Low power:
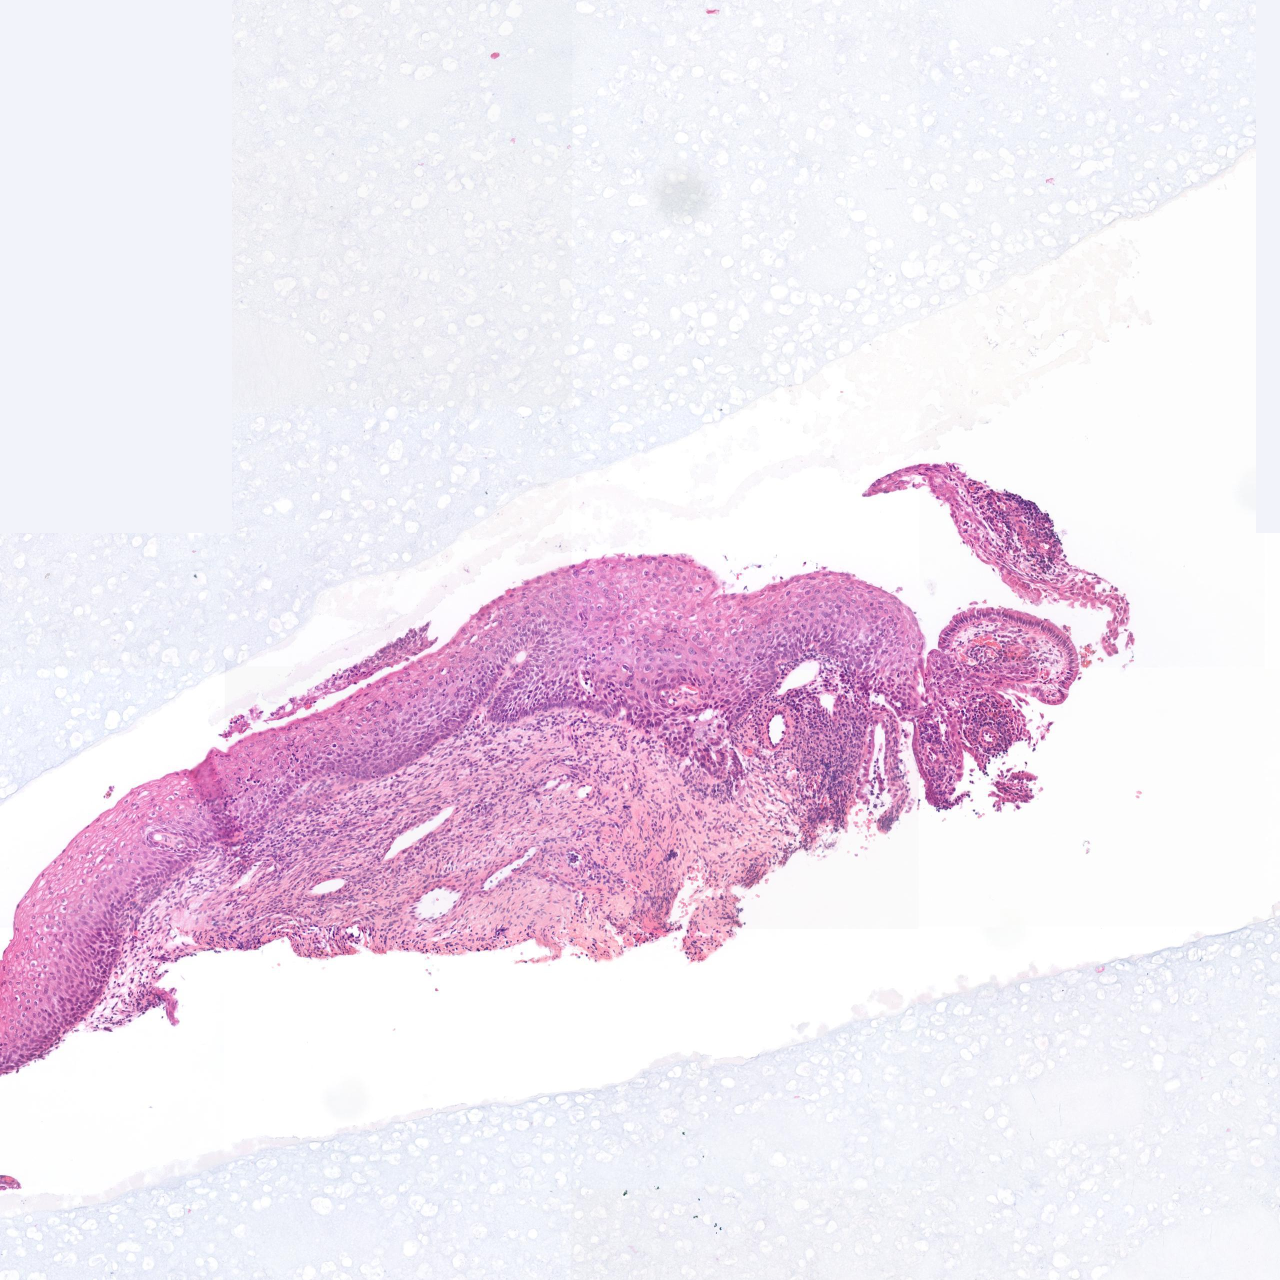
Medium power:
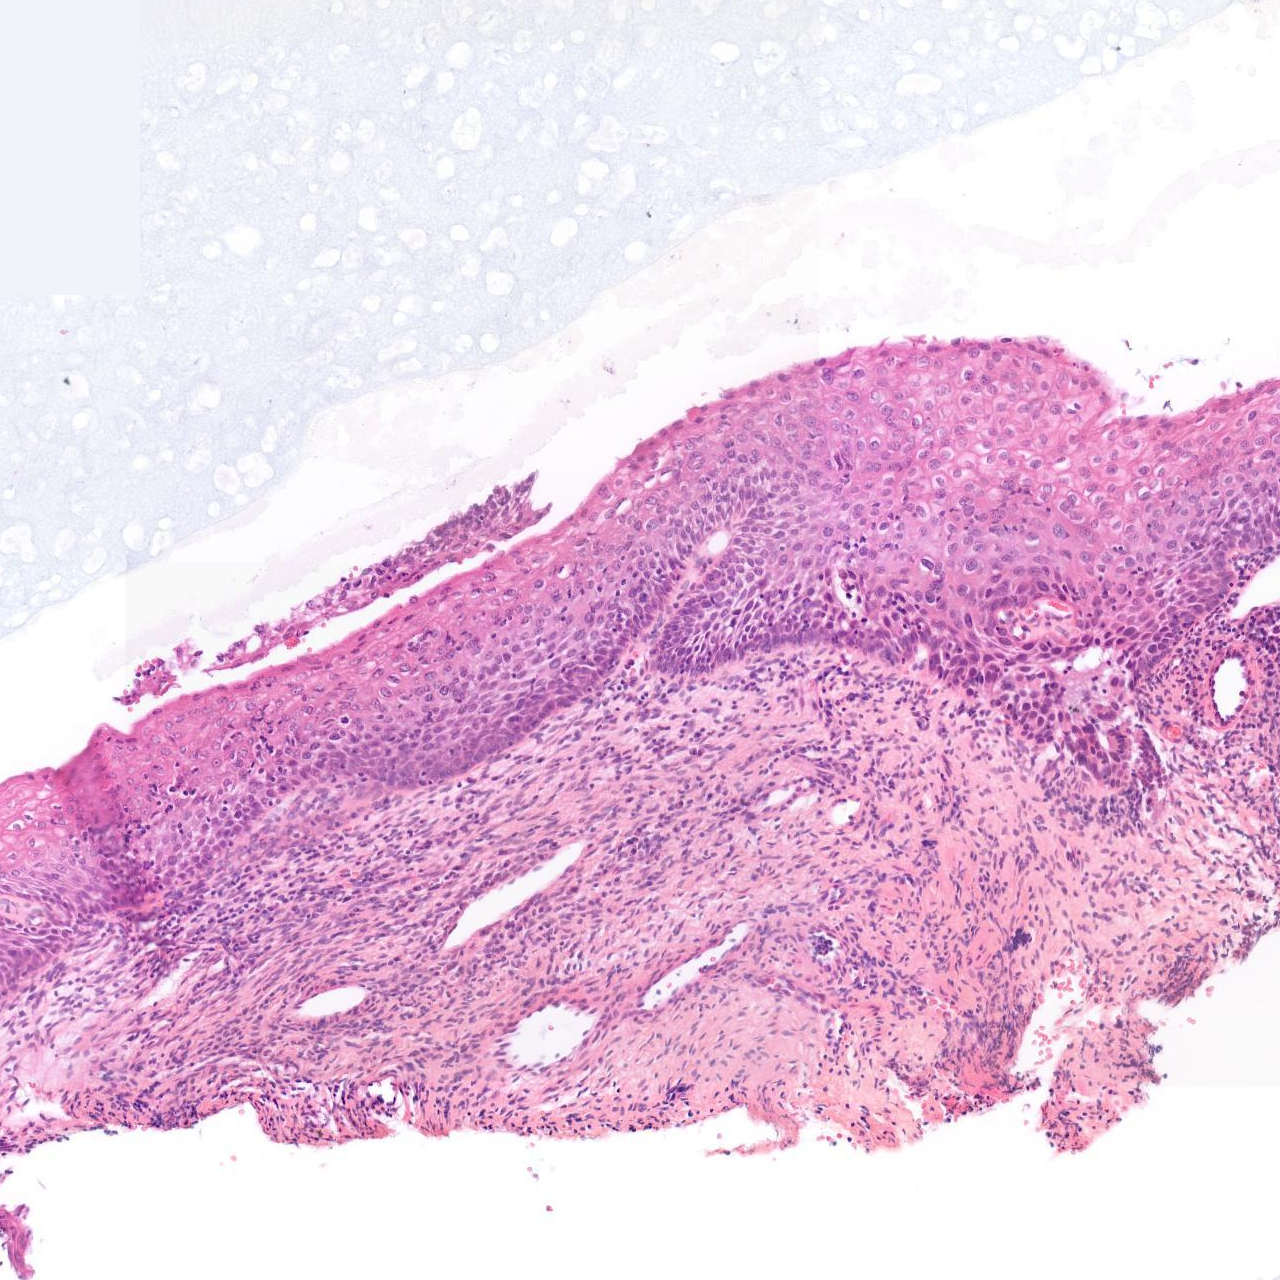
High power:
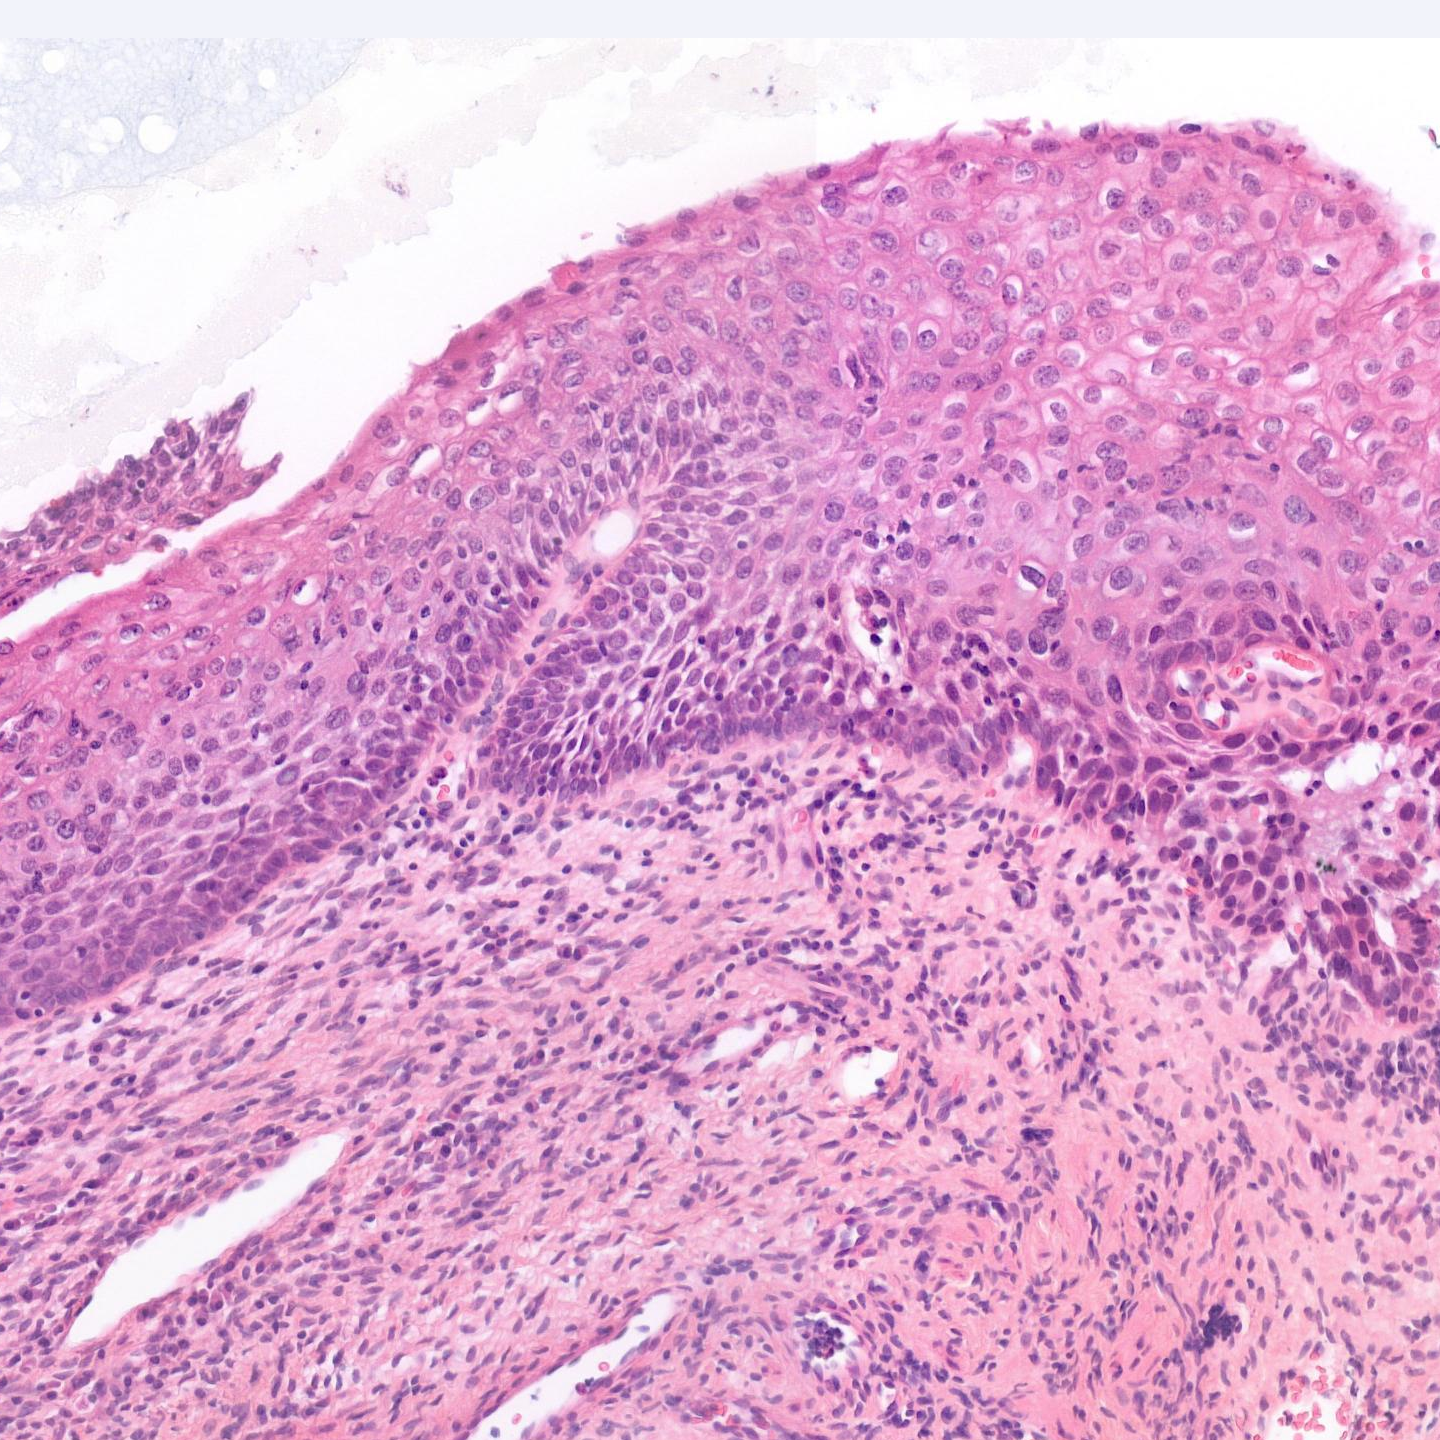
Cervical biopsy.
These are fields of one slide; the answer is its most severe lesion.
Most severe finding on the slide: high-grade squamous intraepithelial lesion.